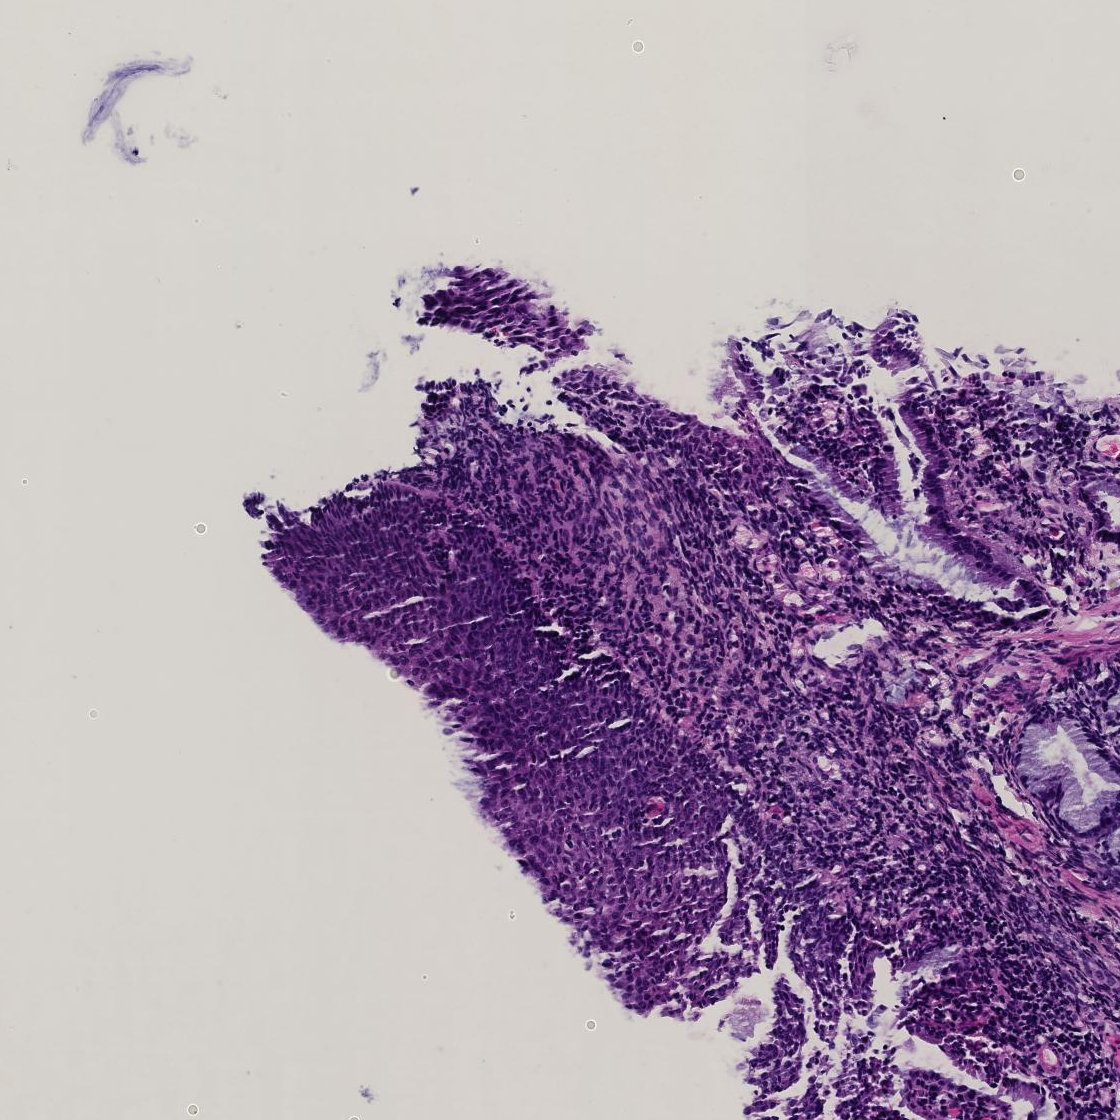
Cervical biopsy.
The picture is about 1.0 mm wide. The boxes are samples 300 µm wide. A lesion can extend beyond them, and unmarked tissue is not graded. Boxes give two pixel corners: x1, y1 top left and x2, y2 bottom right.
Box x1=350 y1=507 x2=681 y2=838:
High-grade squamous intraepithelial lesion.